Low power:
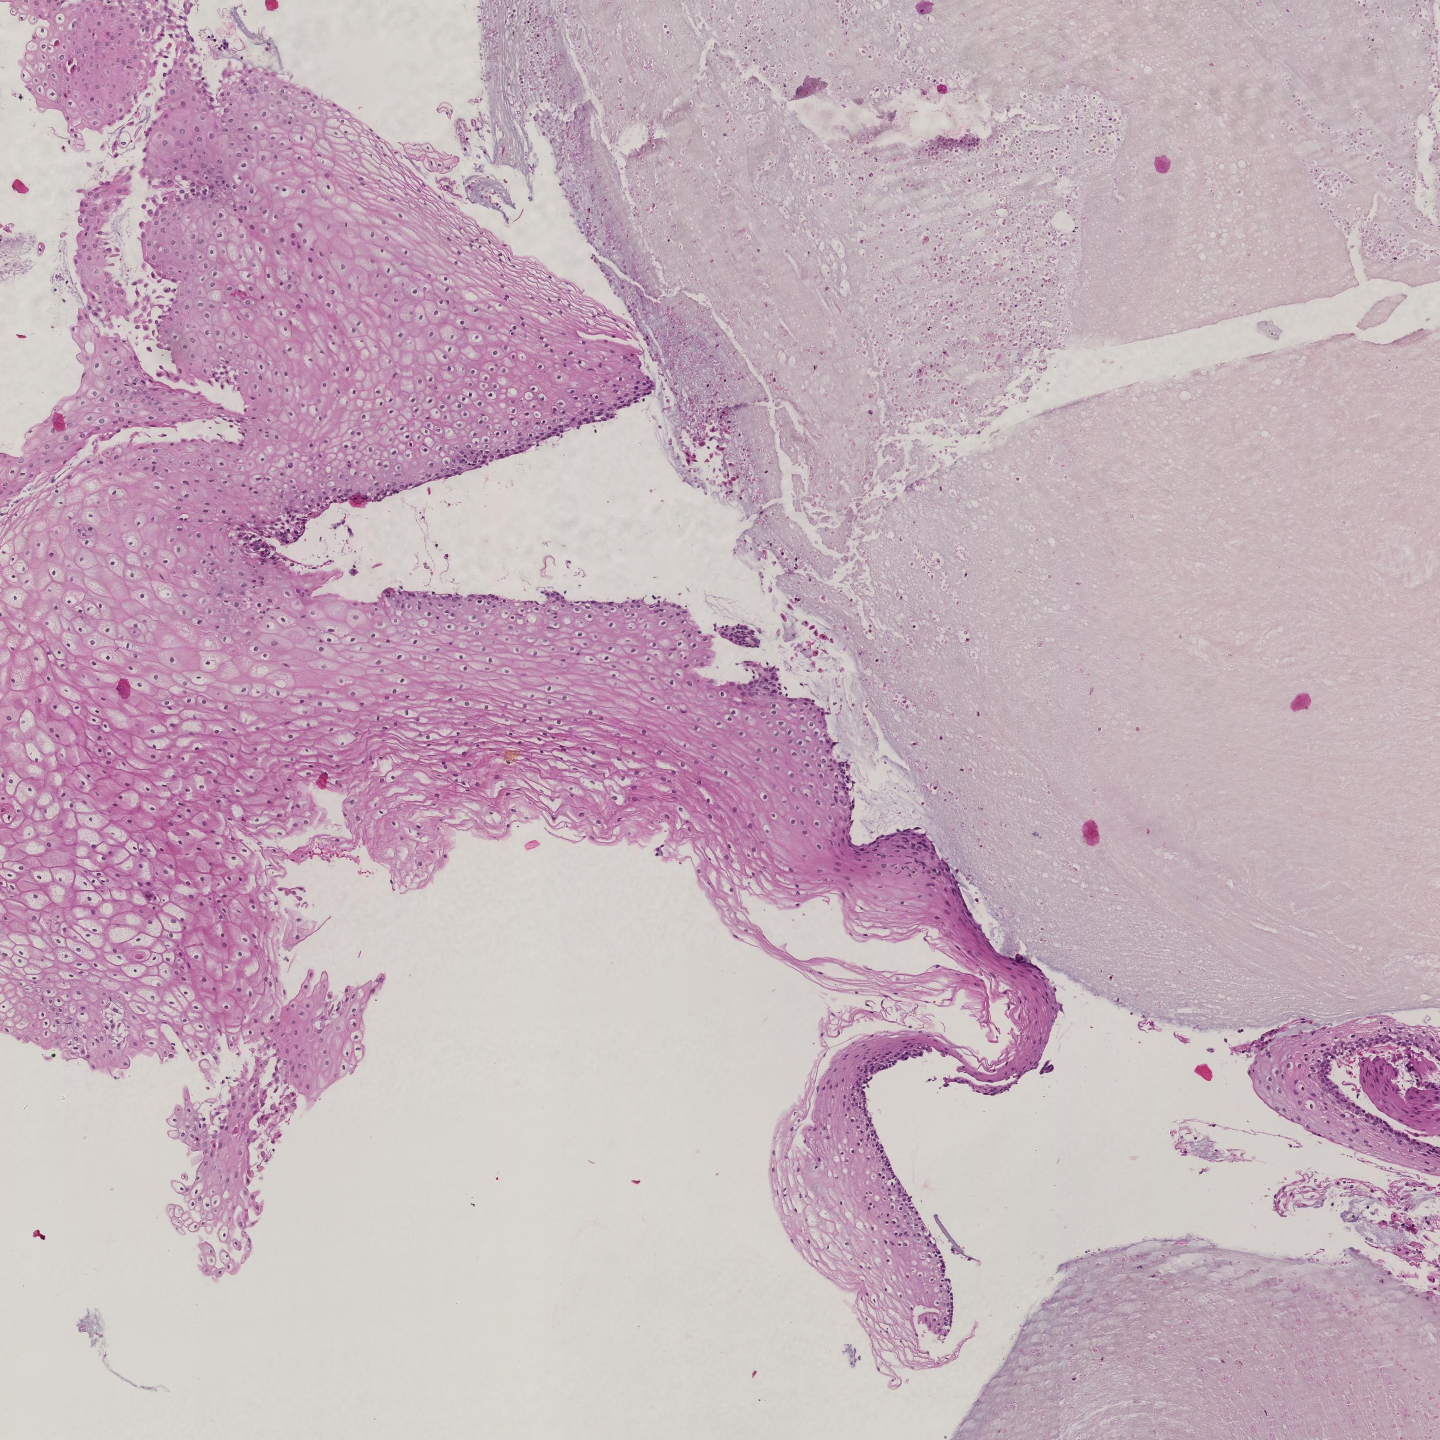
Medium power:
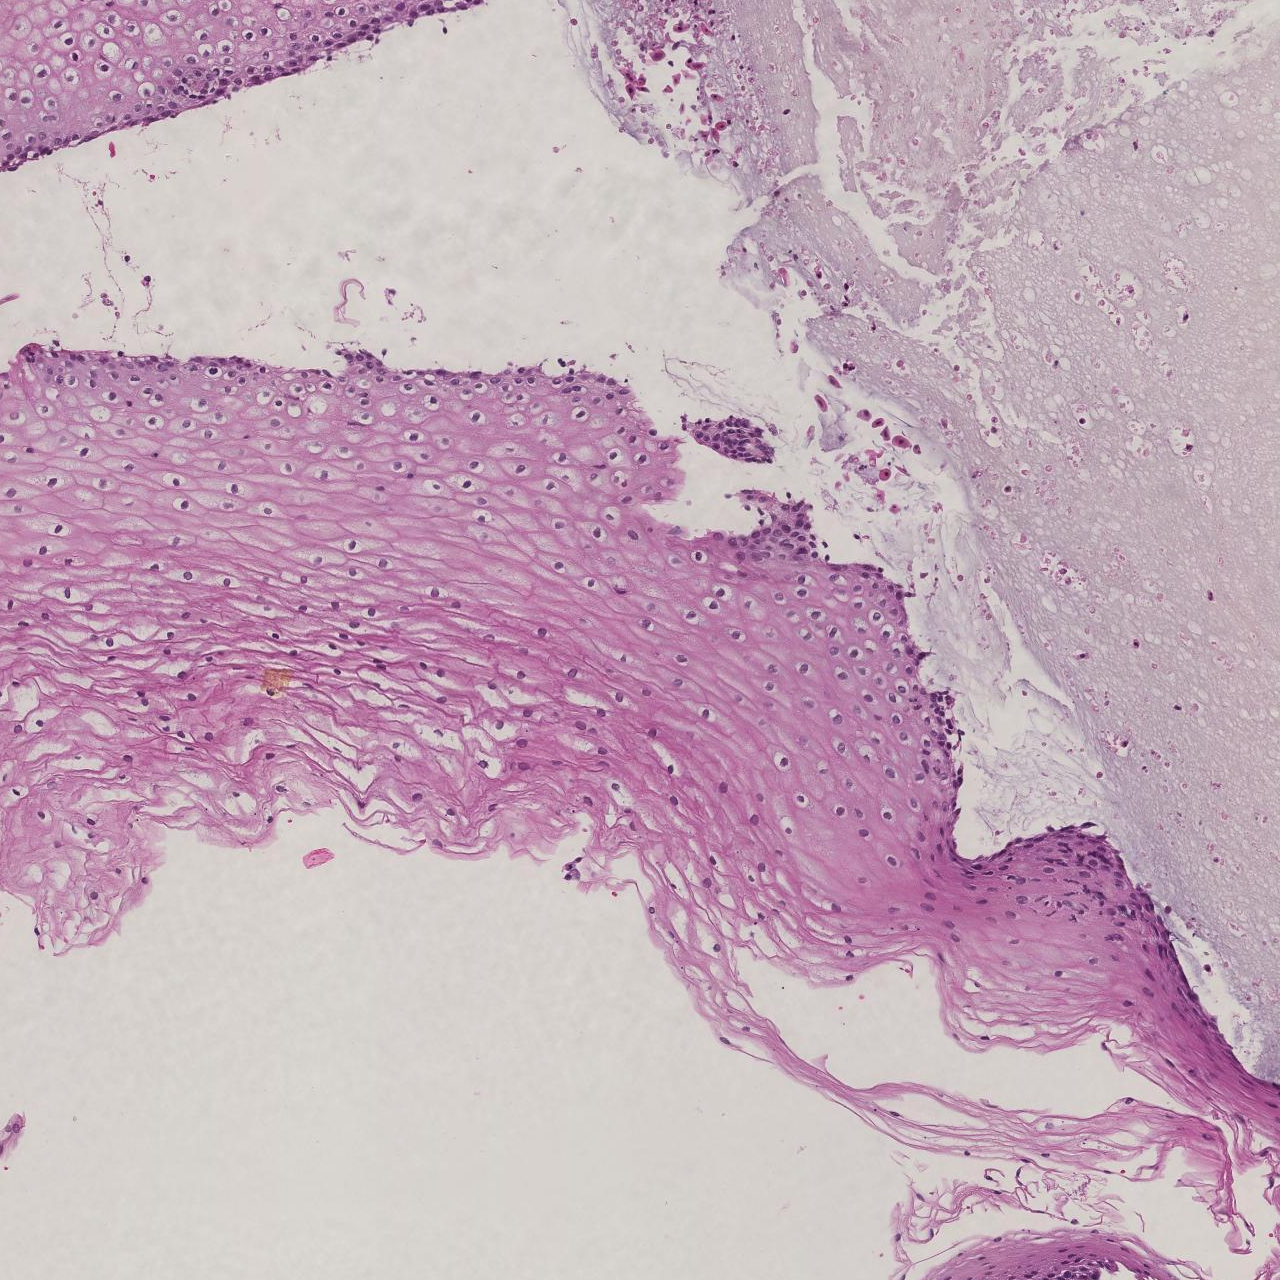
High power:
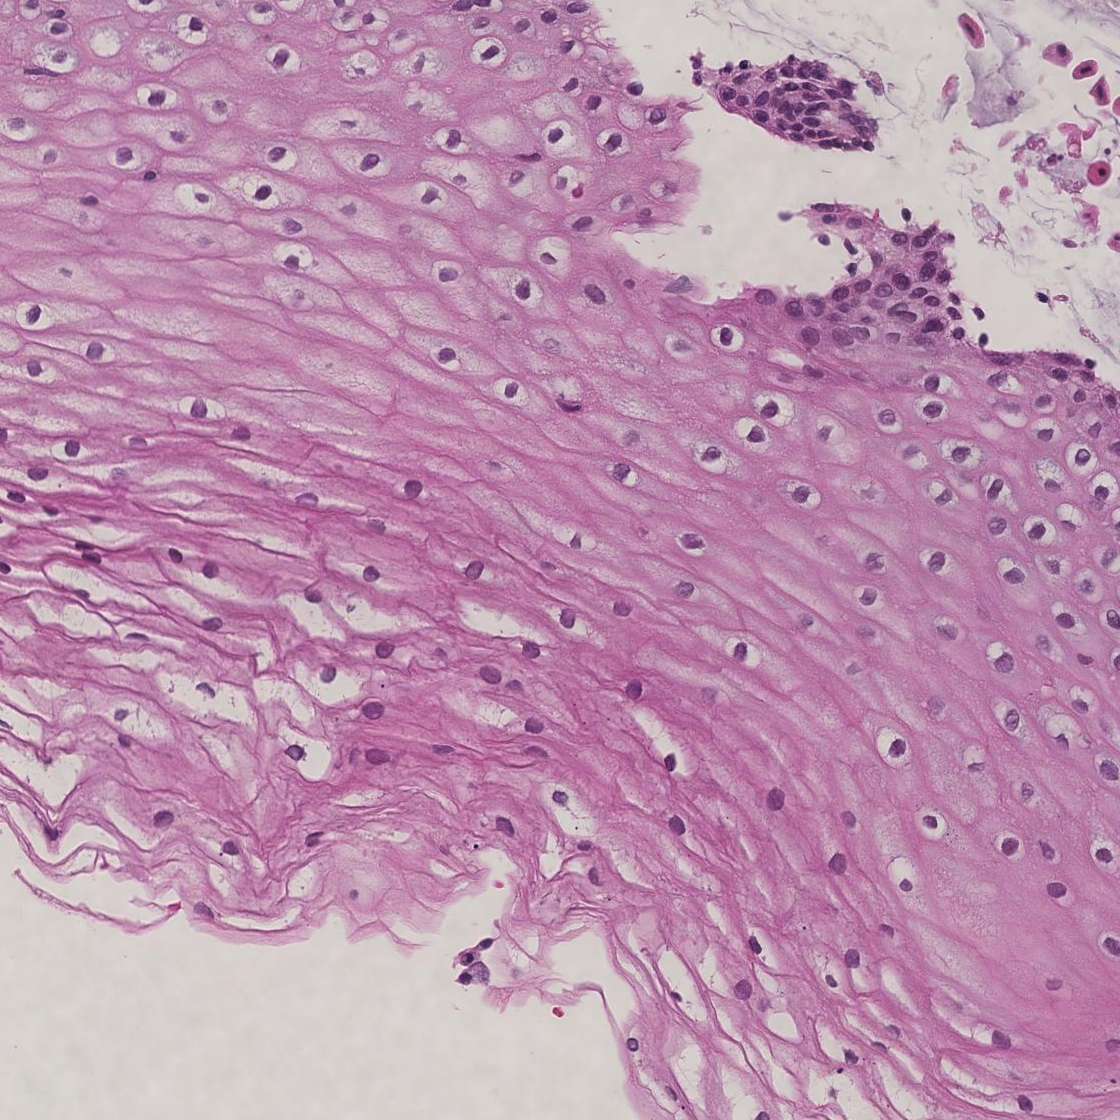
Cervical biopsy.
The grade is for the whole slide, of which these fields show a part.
Most severe finding on the slide: benign.